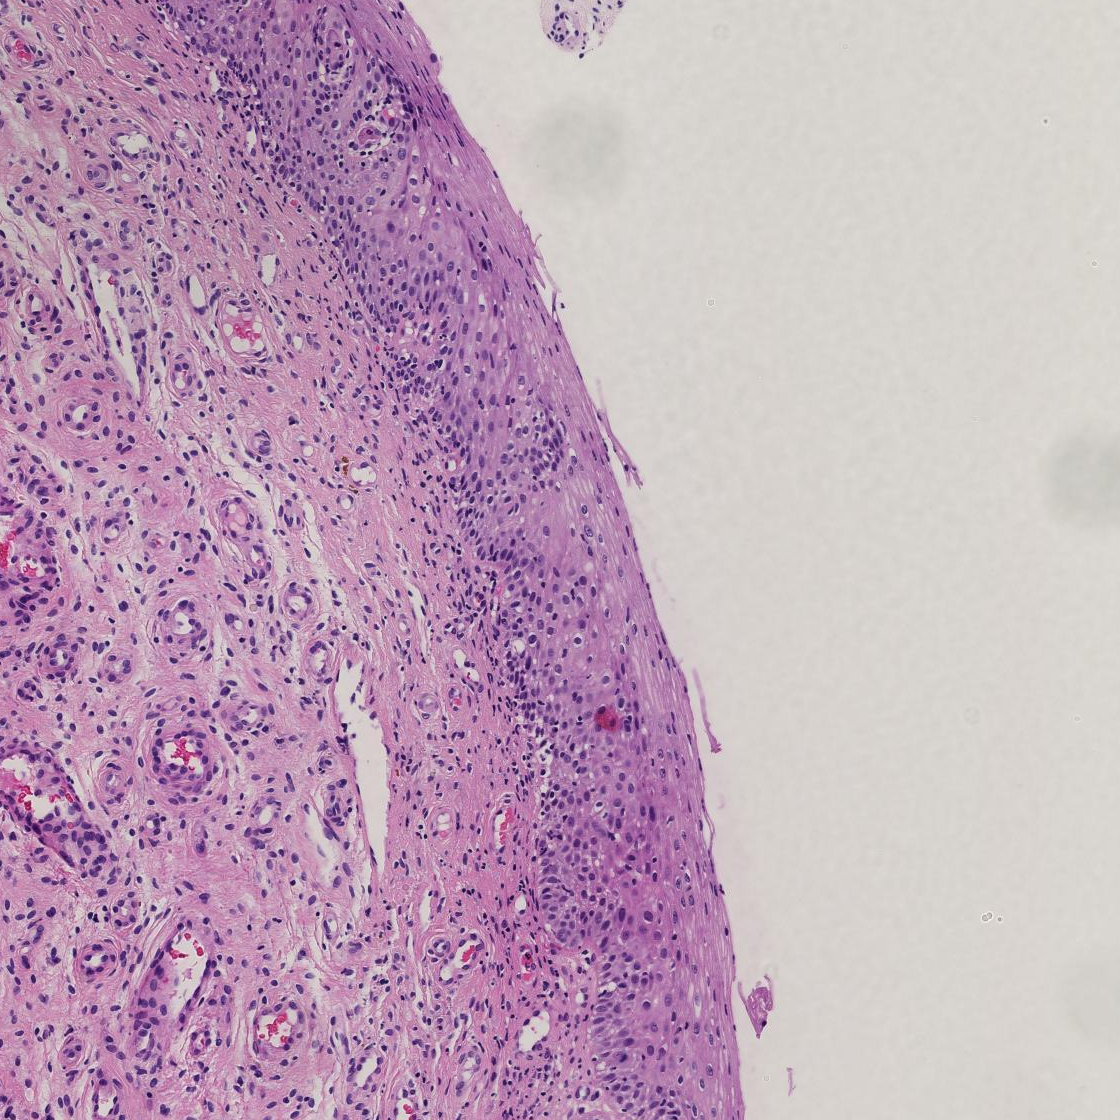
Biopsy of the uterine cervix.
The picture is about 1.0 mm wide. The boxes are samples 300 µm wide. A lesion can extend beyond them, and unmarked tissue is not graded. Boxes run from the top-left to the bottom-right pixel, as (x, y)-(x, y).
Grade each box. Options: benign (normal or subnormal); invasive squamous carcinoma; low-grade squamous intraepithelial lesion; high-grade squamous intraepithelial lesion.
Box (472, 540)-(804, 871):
Benign (normal or subnormal).
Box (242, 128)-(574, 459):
Benign (normal or subnormal).
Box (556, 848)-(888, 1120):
Benign (normal or subnormal).